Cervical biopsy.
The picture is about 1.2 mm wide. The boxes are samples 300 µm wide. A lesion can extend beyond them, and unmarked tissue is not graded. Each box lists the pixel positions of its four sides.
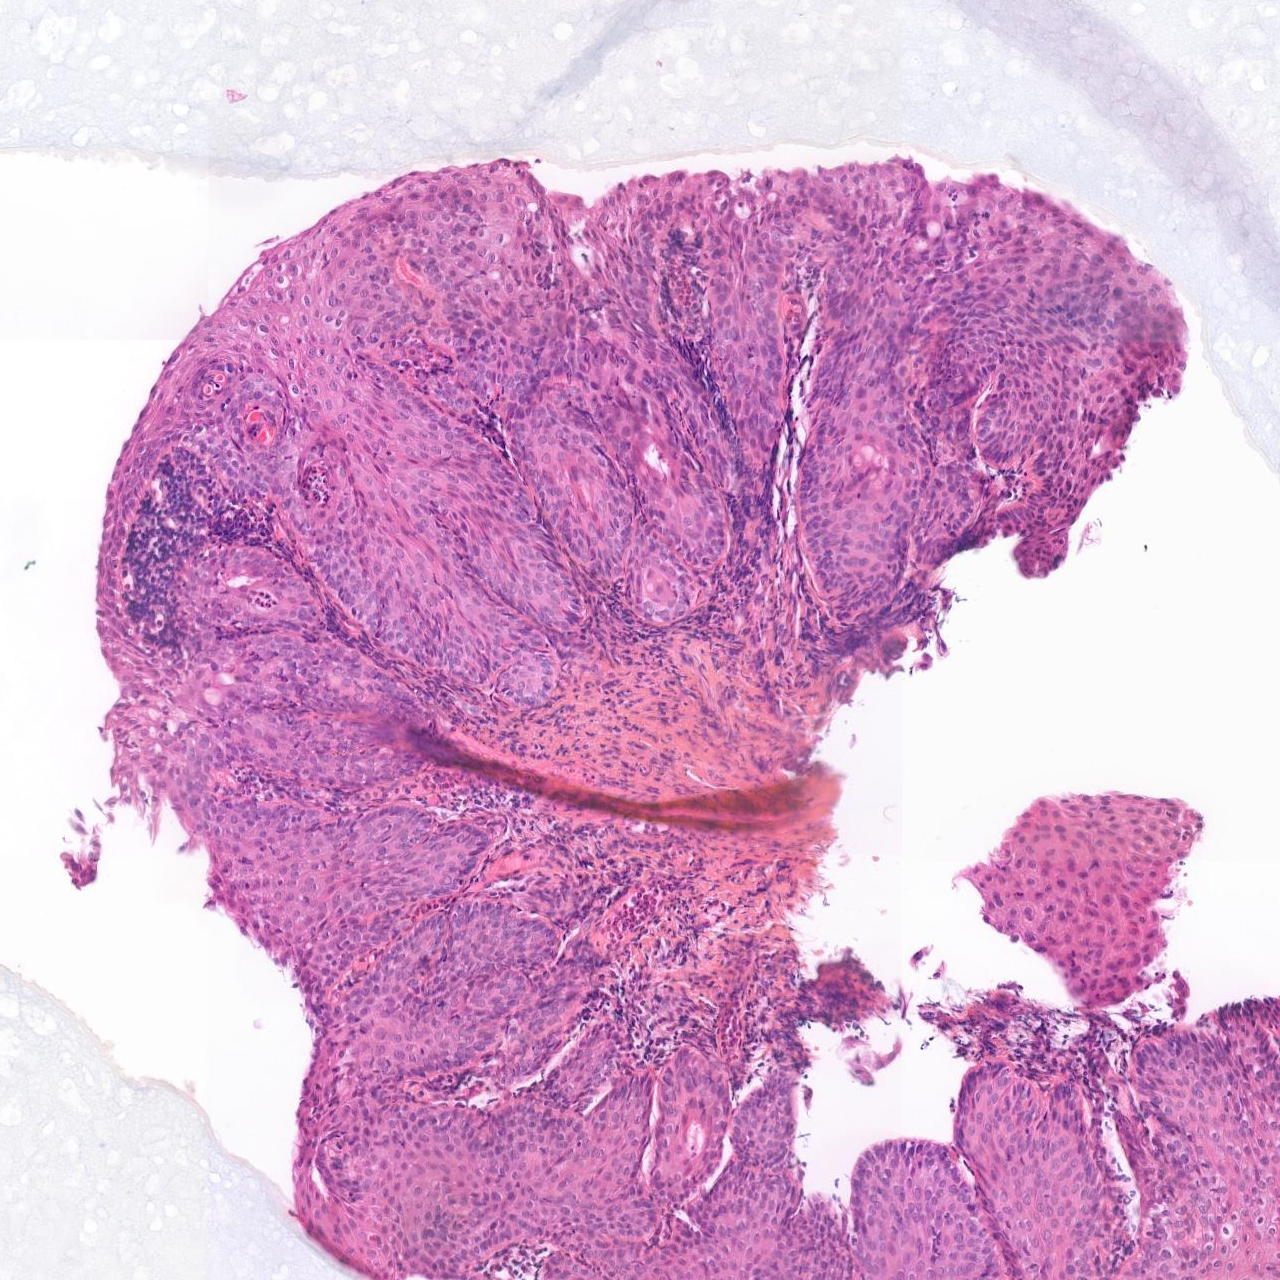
LSIL (low-grade squamous intraepithelial lesion): left=185, top=177, right=495, bottom=487; left=796, top=197, right=1105, bottom=506; left=286, top=851, right=595, bottom=1160; left=1088, top=1028, right=1280, bottom=1280